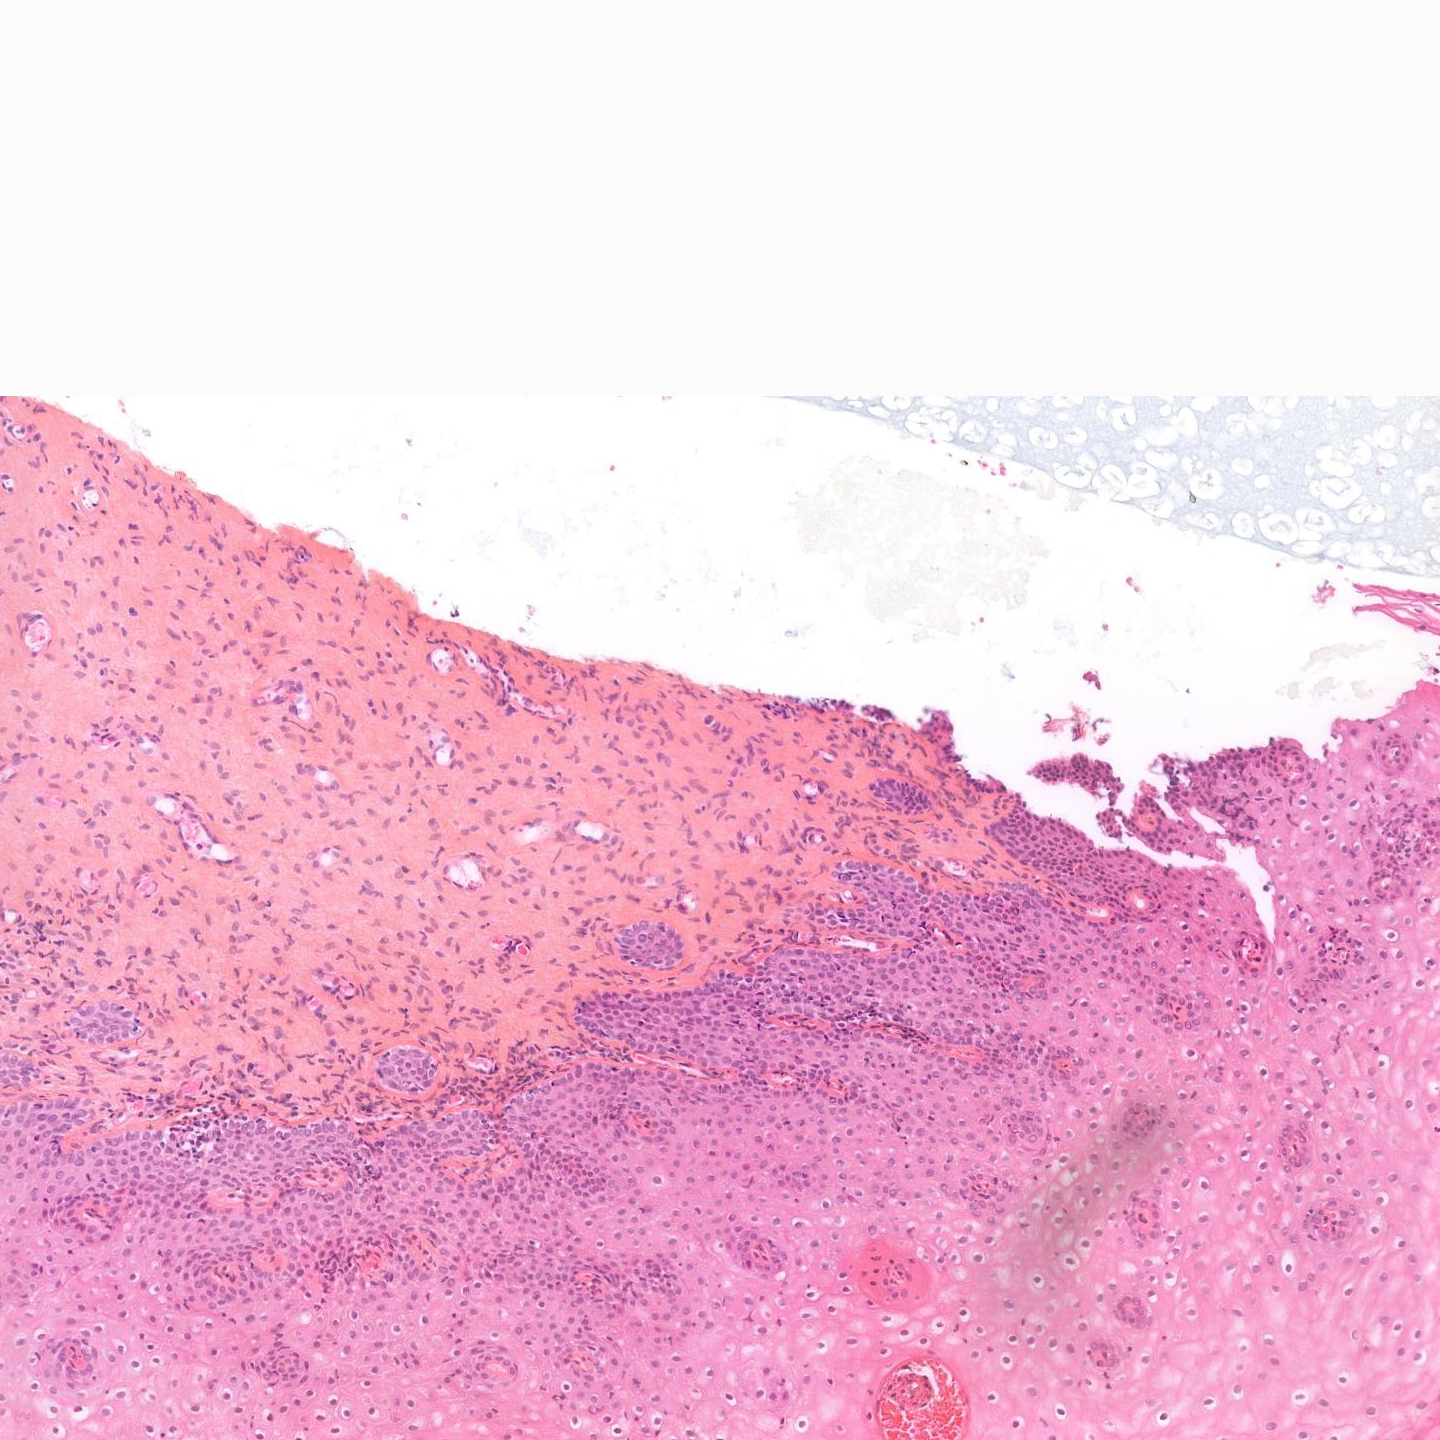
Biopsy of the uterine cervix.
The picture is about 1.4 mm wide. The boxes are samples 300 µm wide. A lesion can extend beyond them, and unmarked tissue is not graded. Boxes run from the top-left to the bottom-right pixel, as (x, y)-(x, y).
Benign: (809, 771)-(1118, 1081); (296, 1031)-(605, 1340)